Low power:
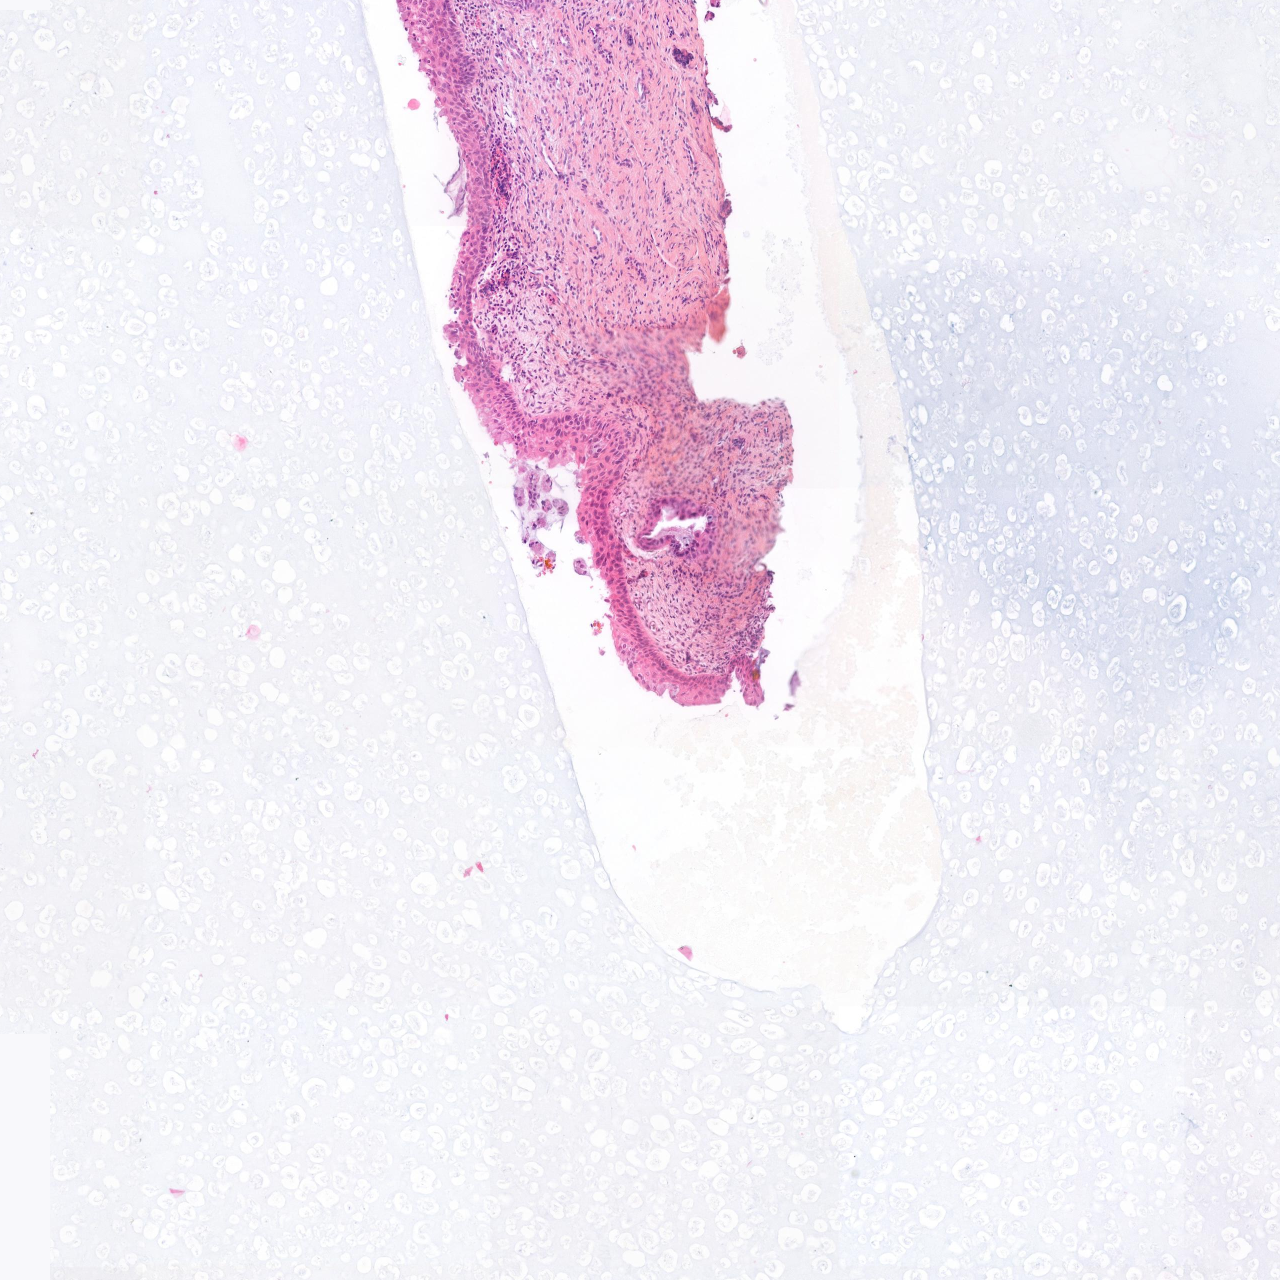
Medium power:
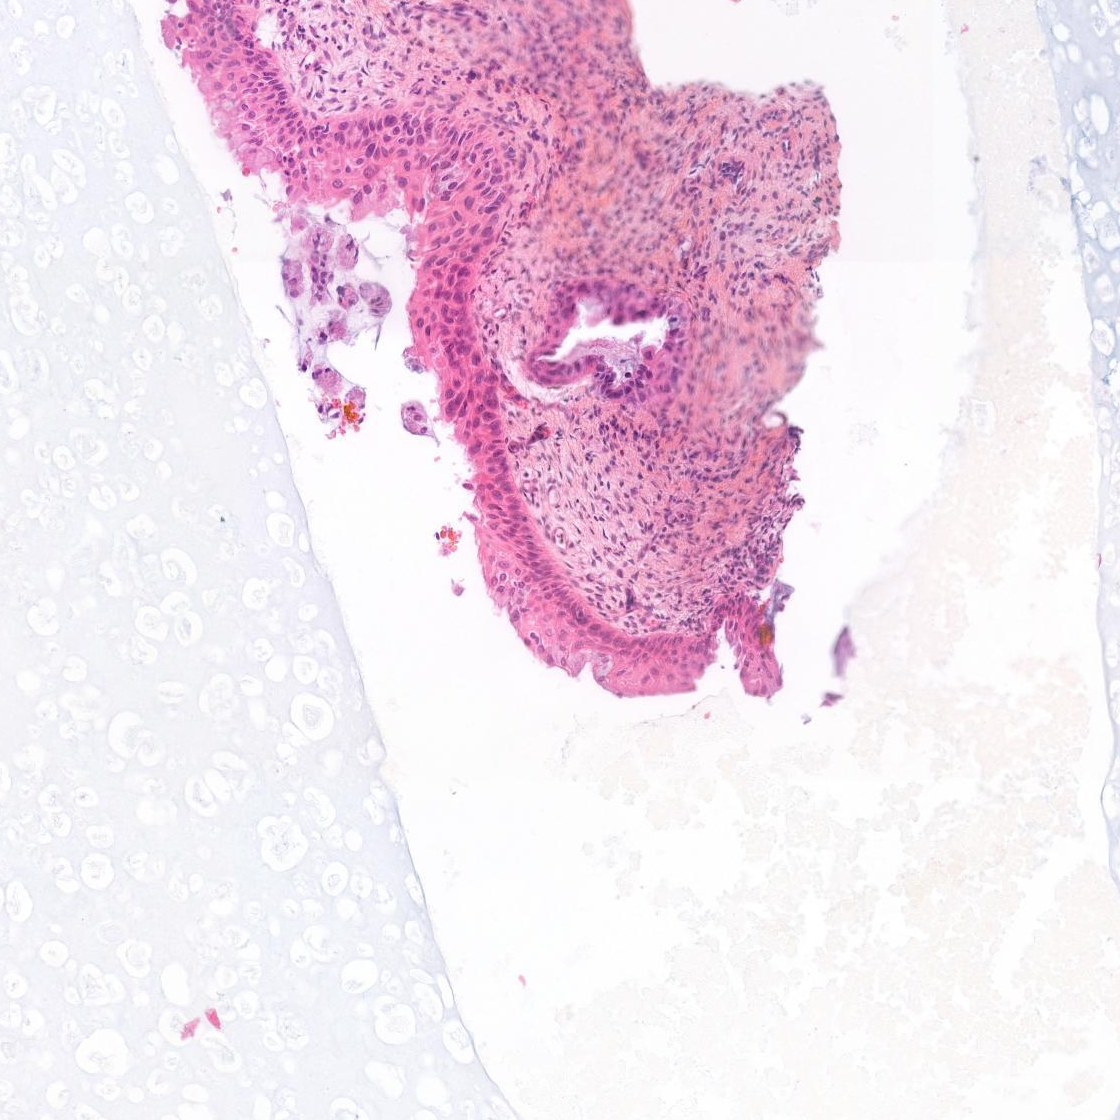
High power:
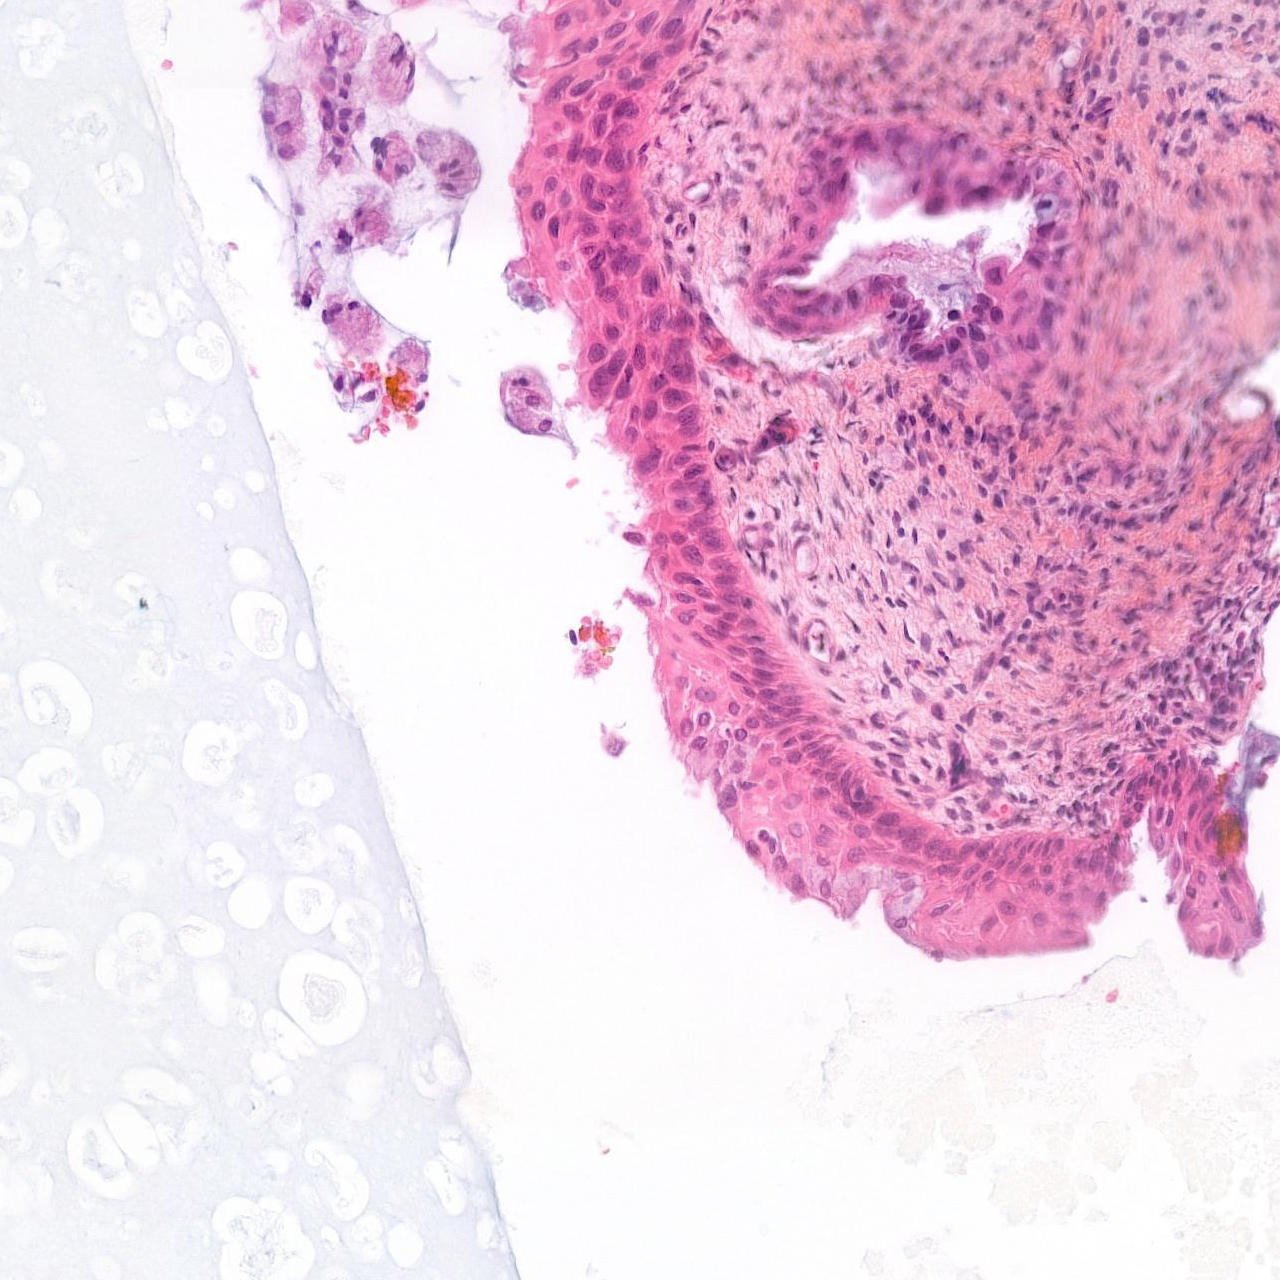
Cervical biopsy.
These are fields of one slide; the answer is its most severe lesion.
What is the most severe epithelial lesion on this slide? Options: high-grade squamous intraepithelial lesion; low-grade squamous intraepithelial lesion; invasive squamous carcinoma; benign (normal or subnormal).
Benign (normal or subnormal).